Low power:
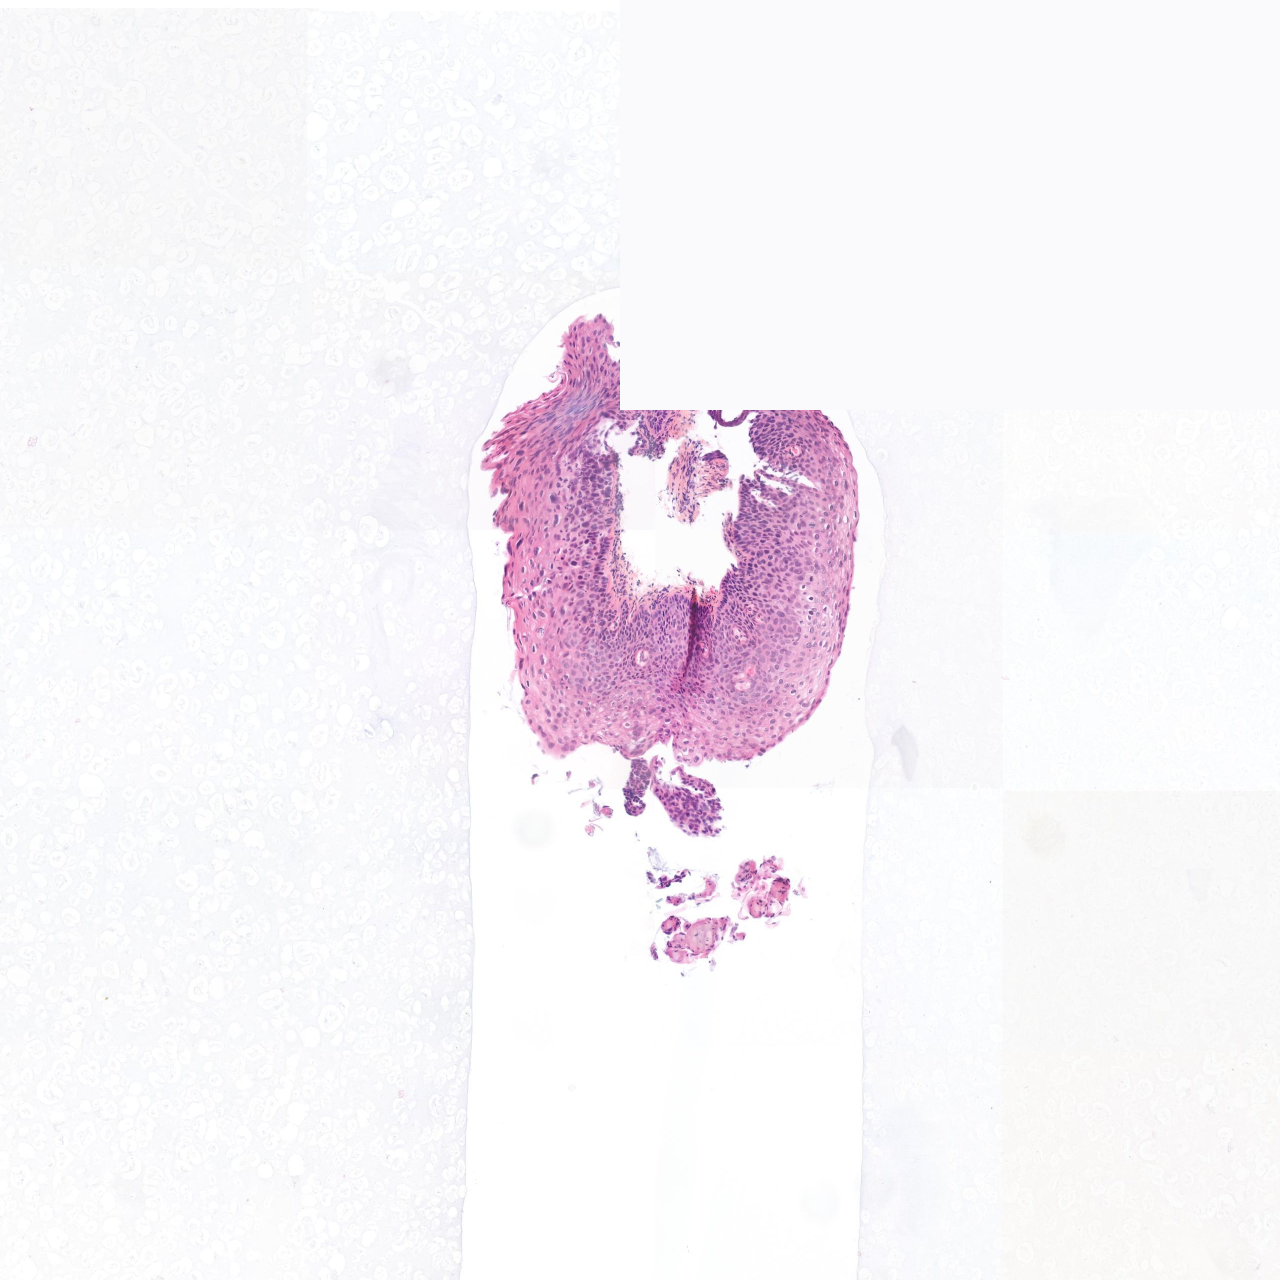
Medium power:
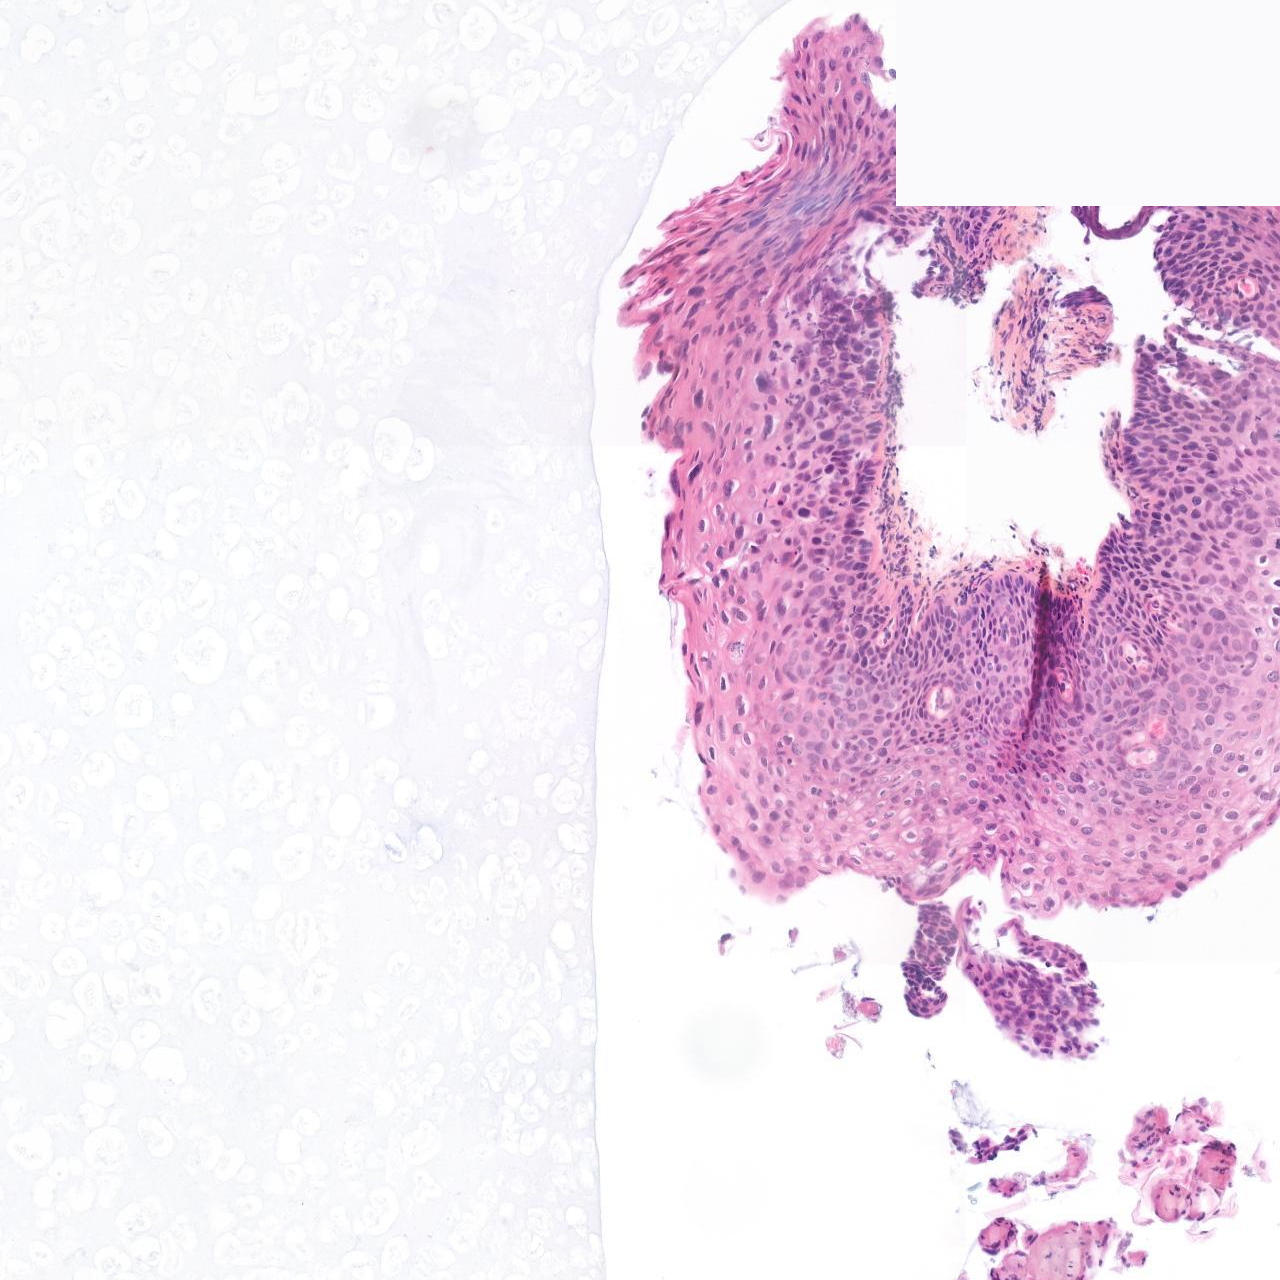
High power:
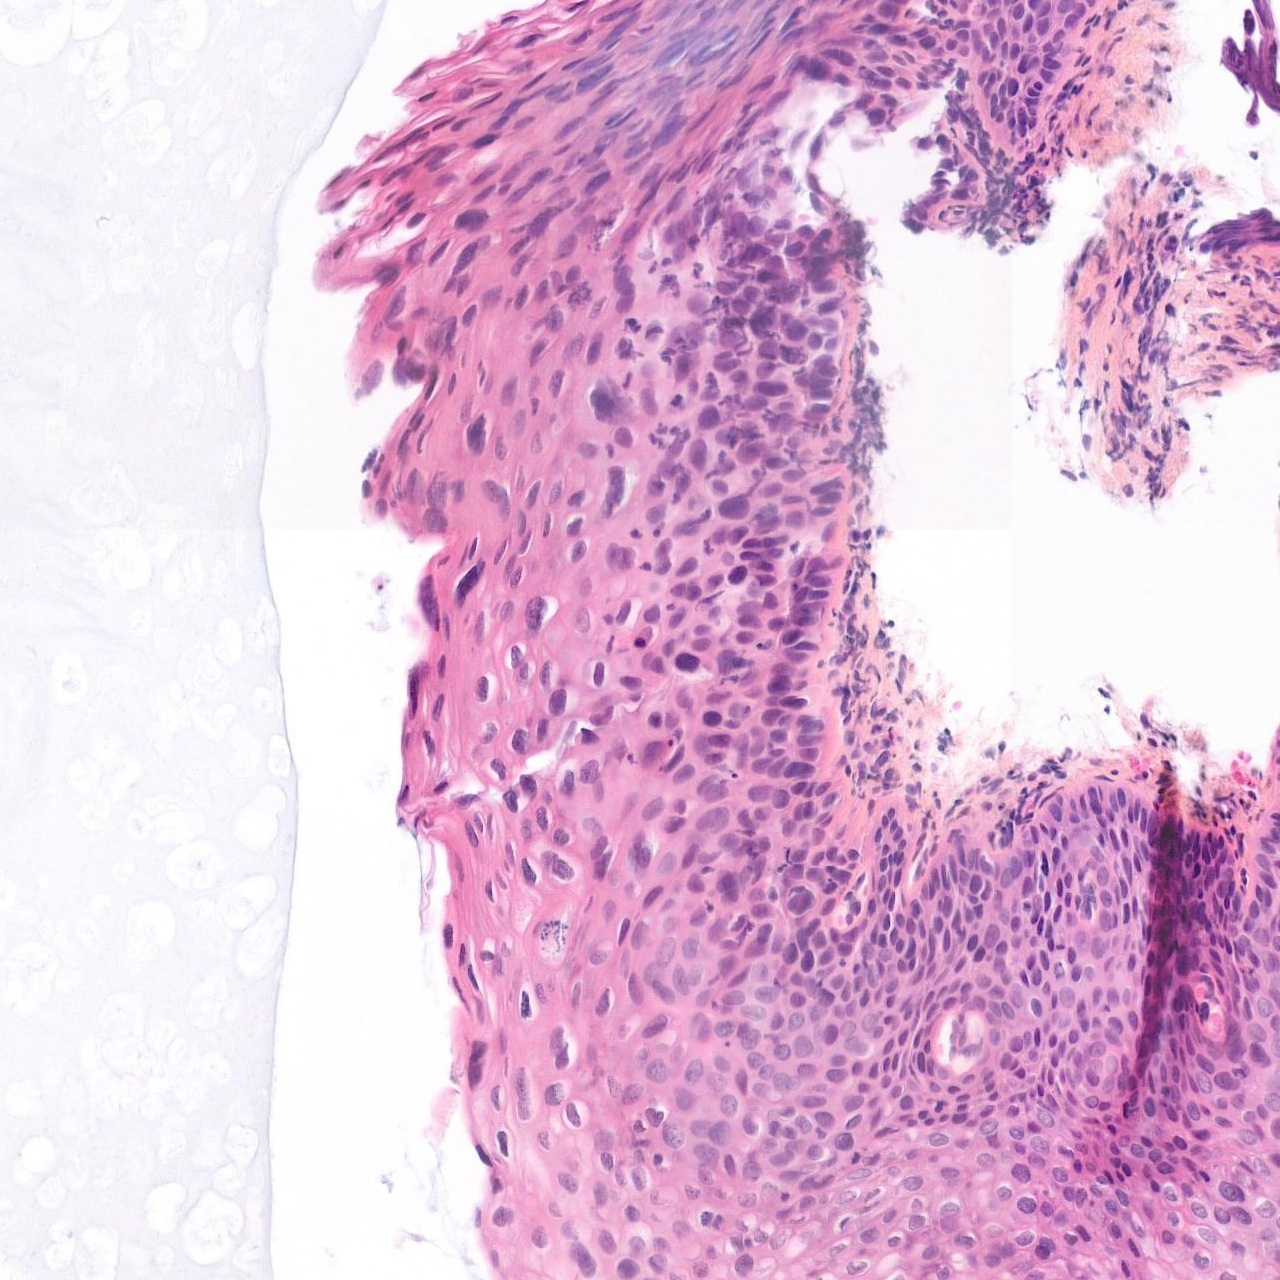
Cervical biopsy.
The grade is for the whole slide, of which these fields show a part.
Slide grade: low-grade squamous intraepithelial lesion.